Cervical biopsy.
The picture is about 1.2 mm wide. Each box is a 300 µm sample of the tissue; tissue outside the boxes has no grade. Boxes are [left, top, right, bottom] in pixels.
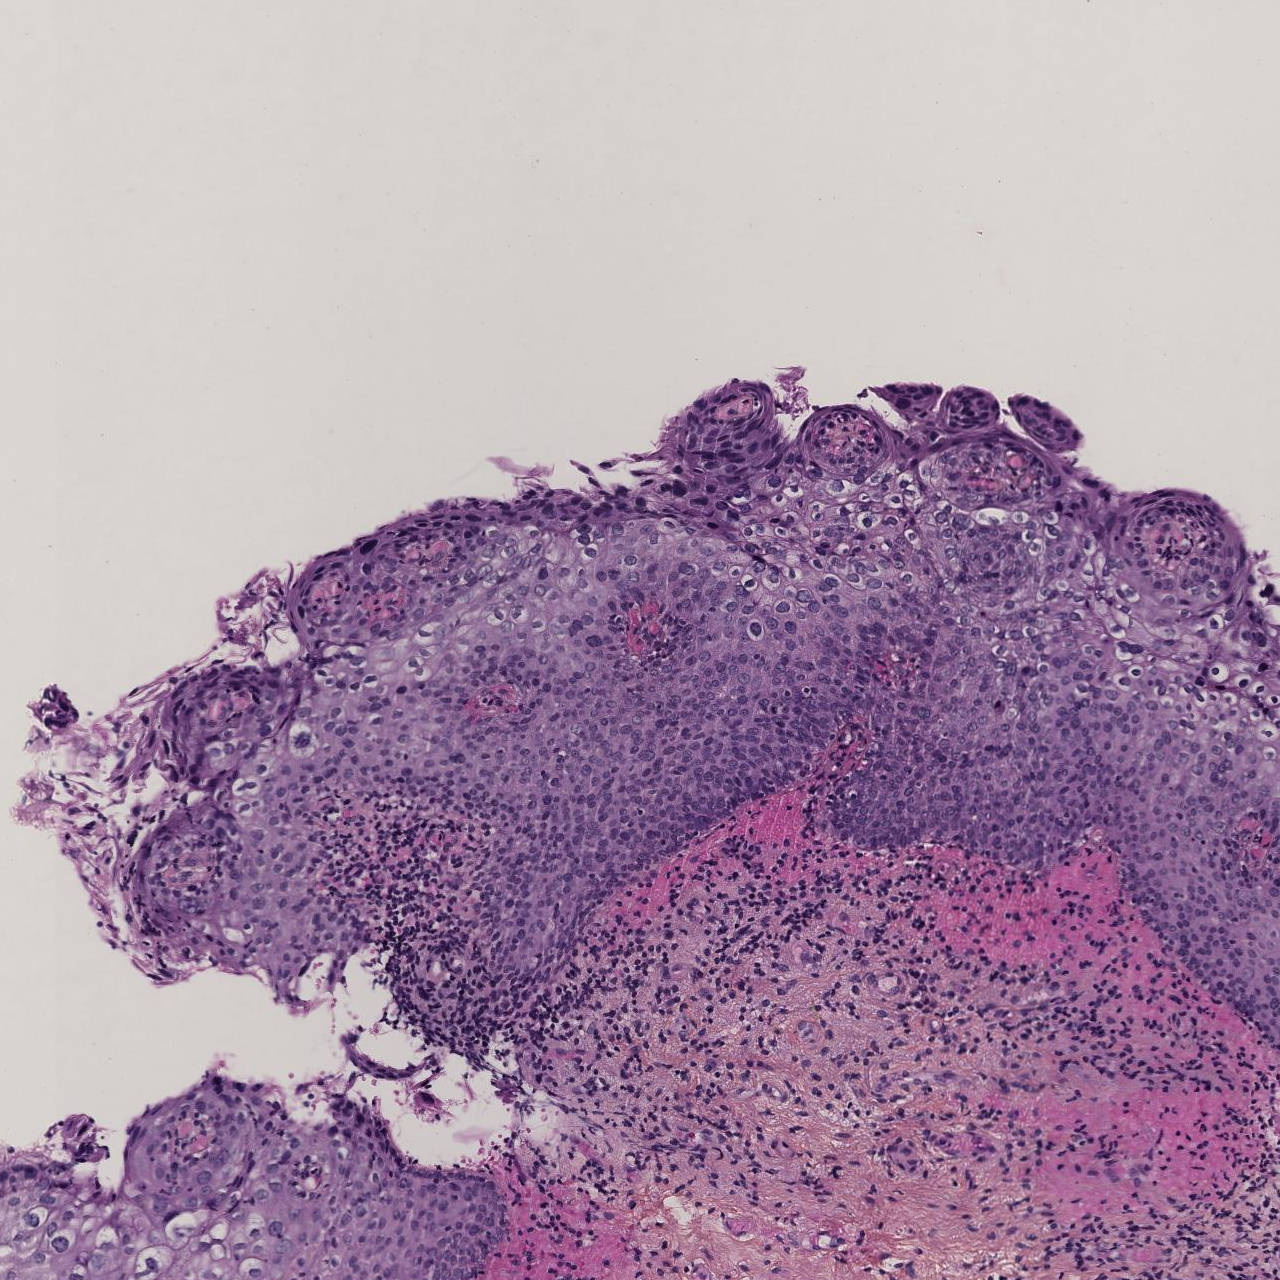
HSIL (high-grade squamous intraepithelial lesion): [442, 703, 773, 1035]; [841, 672, 1172, 1004]
Low-grade squamous intraepithelial lesion: [35, 1102, 366, 1280]